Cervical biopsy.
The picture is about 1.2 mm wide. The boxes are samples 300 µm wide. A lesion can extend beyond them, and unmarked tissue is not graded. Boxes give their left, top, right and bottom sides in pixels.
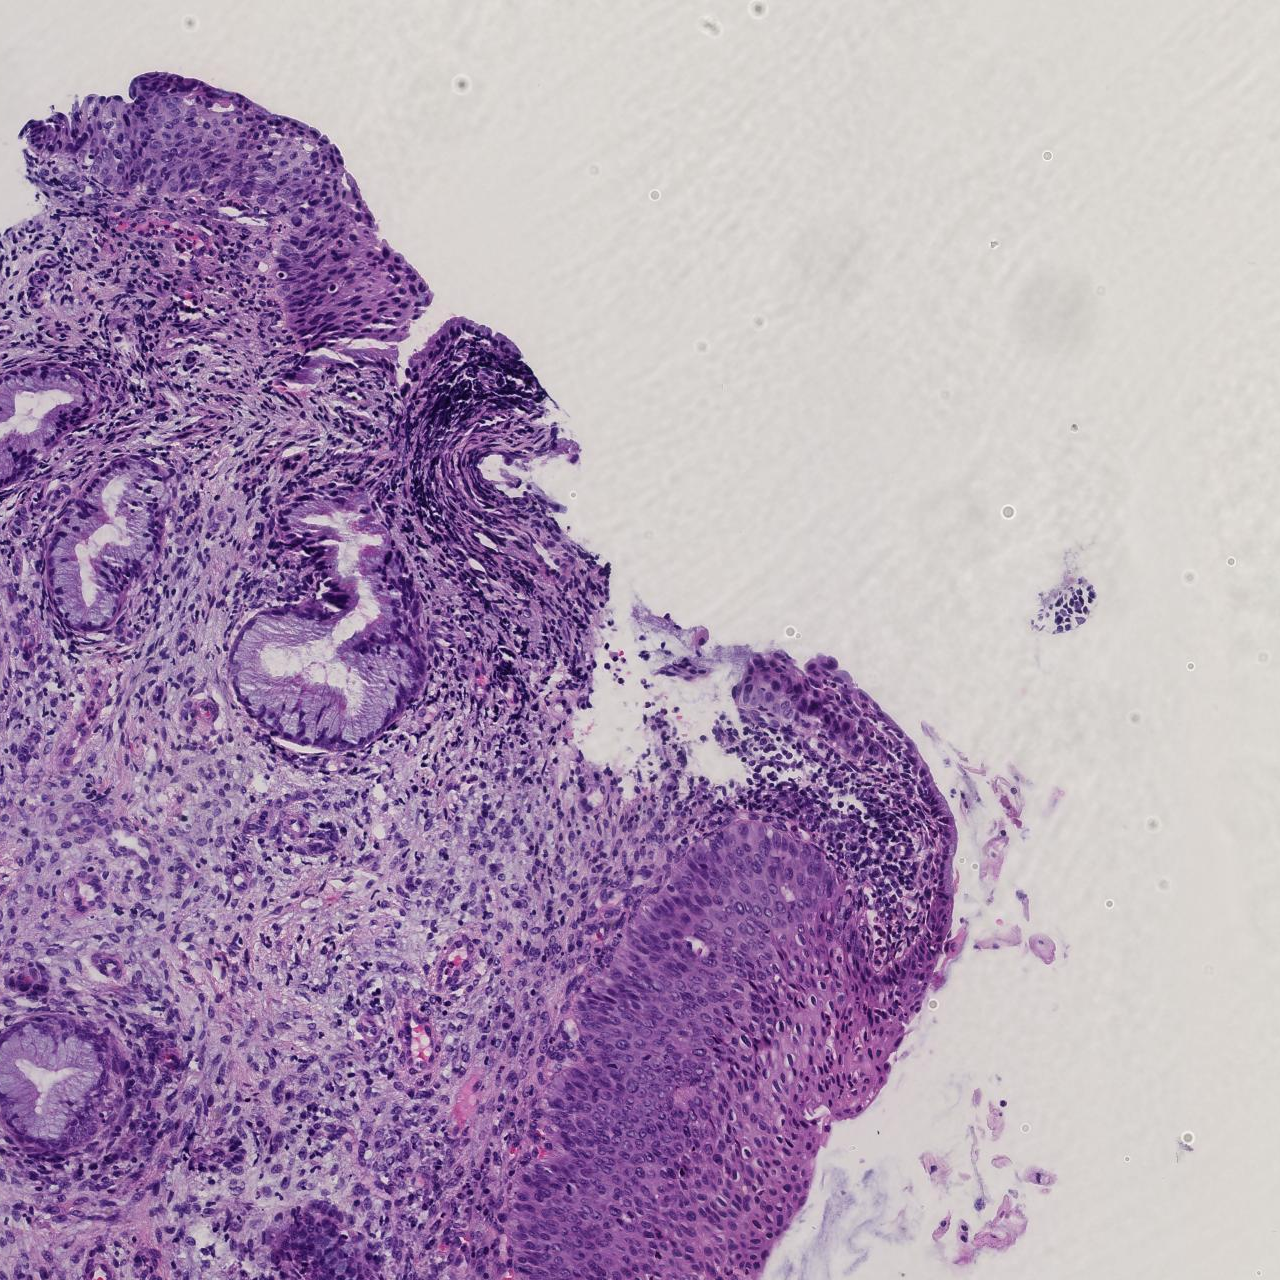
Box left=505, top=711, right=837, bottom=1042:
High-grade squamous intraepithelial lesion.
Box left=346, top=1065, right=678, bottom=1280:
High-grade squamous intraepithelial lesion.